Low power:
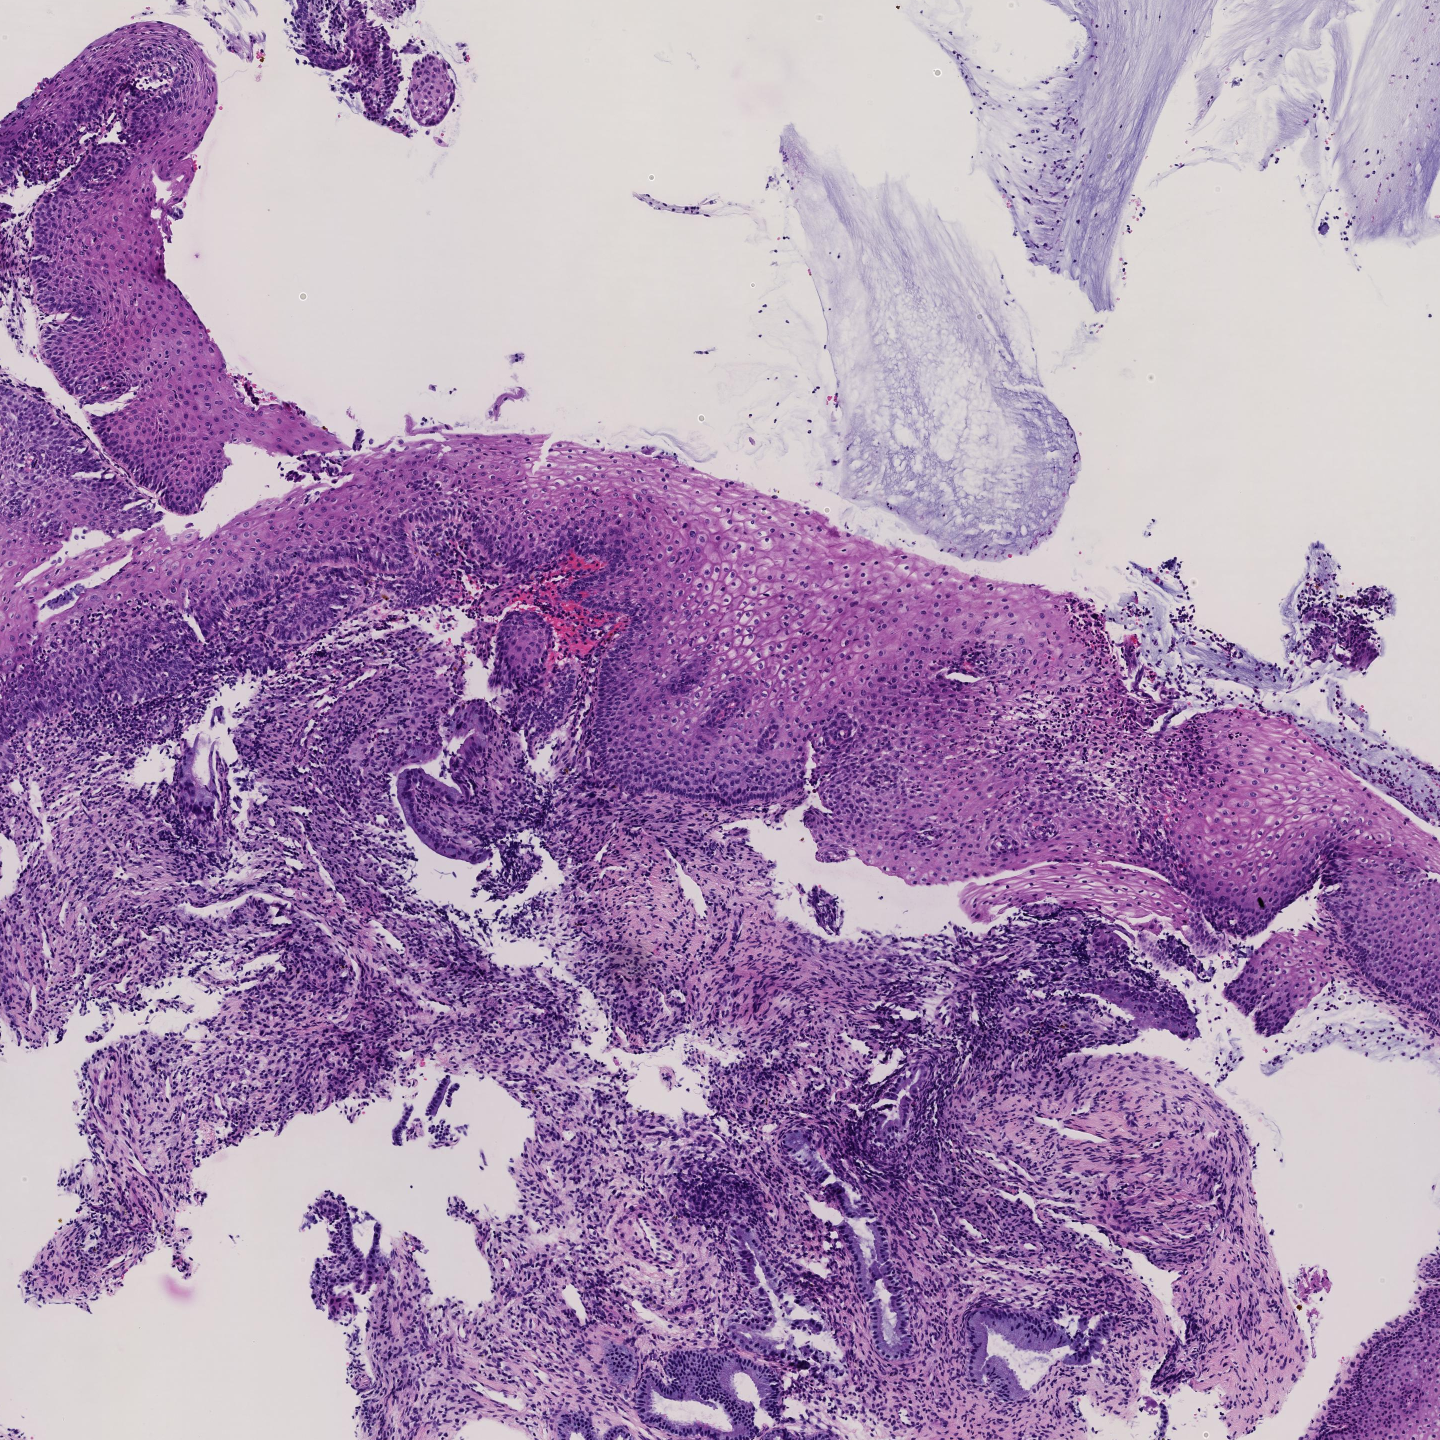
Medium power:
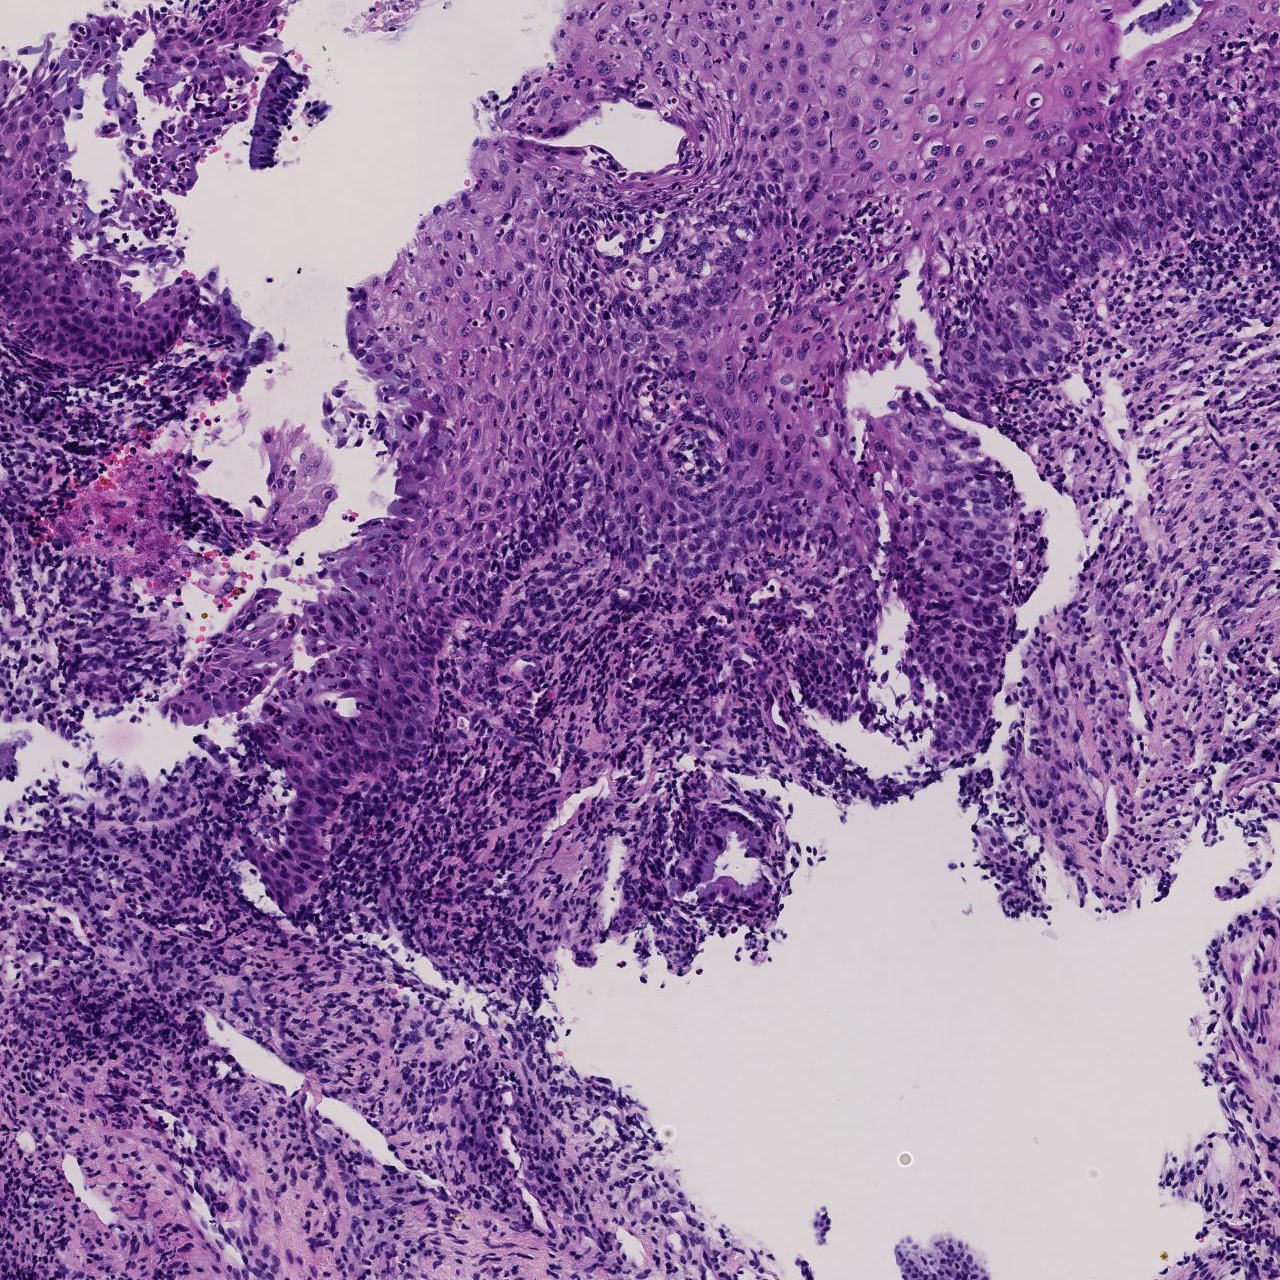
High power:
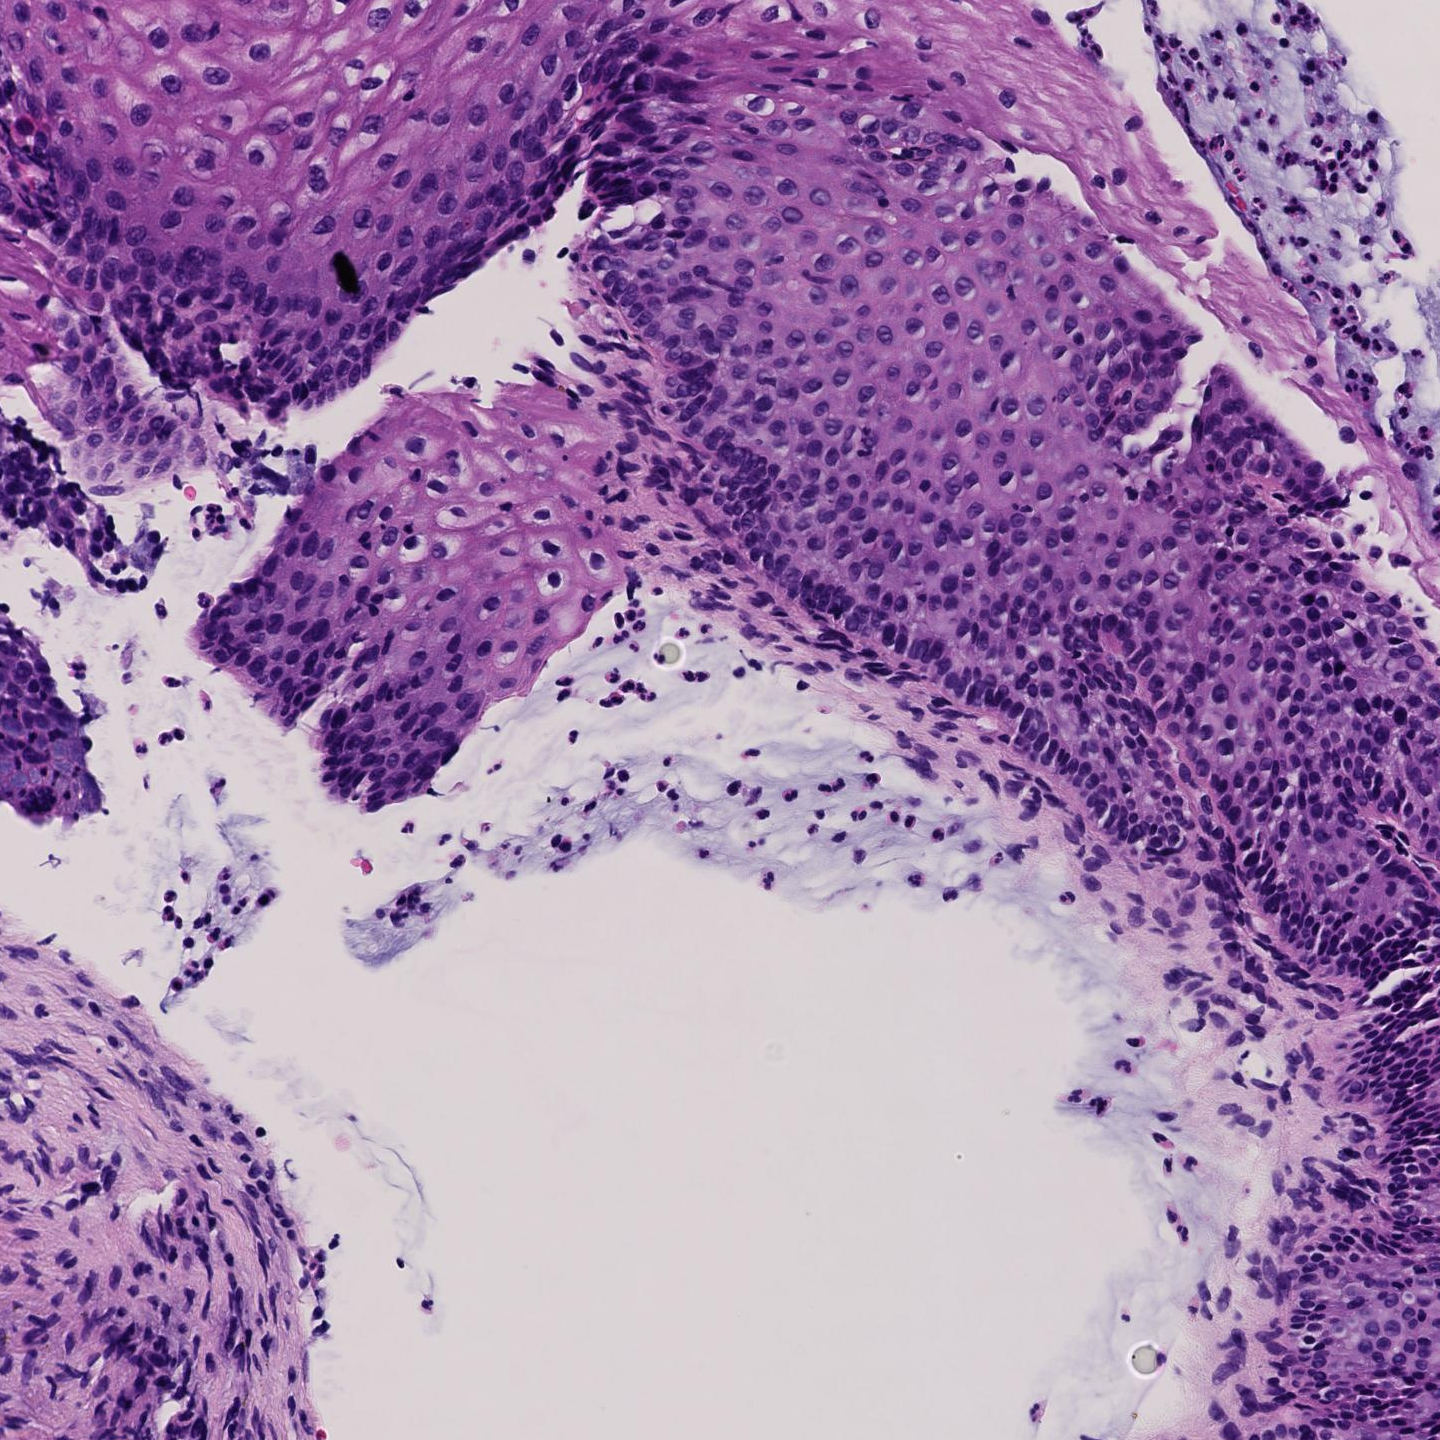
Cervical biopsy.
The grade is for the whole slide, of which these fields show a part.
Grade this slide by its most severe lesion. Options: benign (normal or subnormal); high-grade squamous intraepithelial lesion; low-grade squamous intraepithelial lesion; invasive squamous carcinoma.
Benign (normal or subnormal).